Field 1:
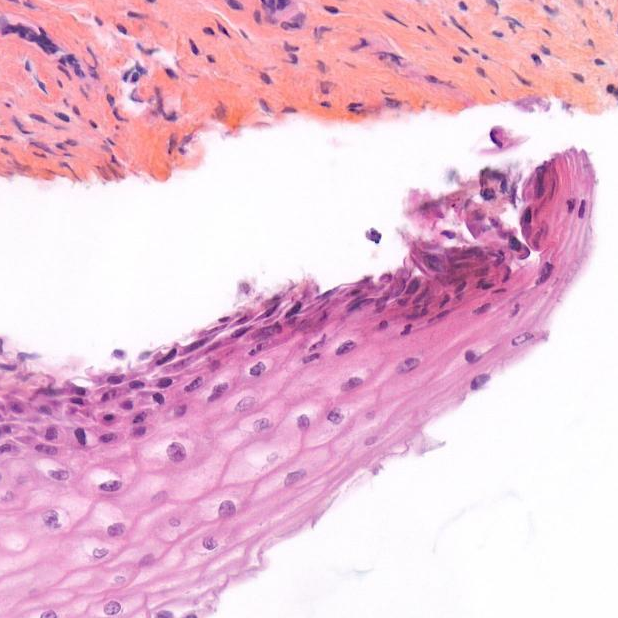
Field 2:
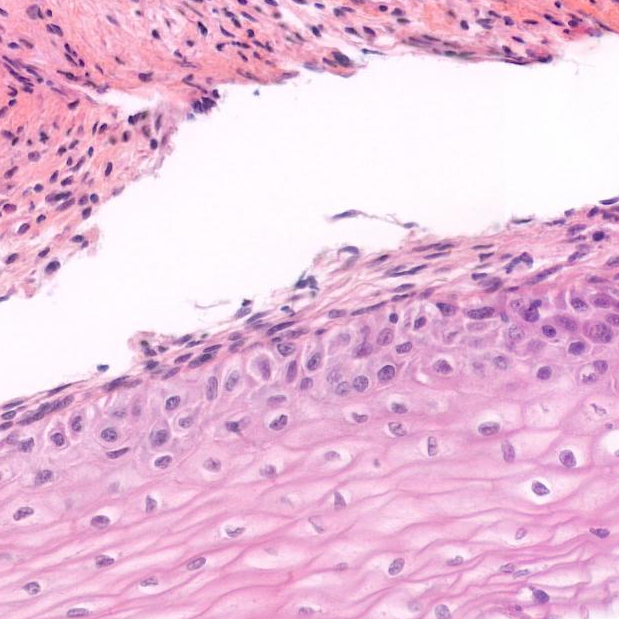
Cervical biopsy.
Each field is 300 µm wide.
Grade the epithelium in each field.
Field 1: benign.
Field 2: benign.